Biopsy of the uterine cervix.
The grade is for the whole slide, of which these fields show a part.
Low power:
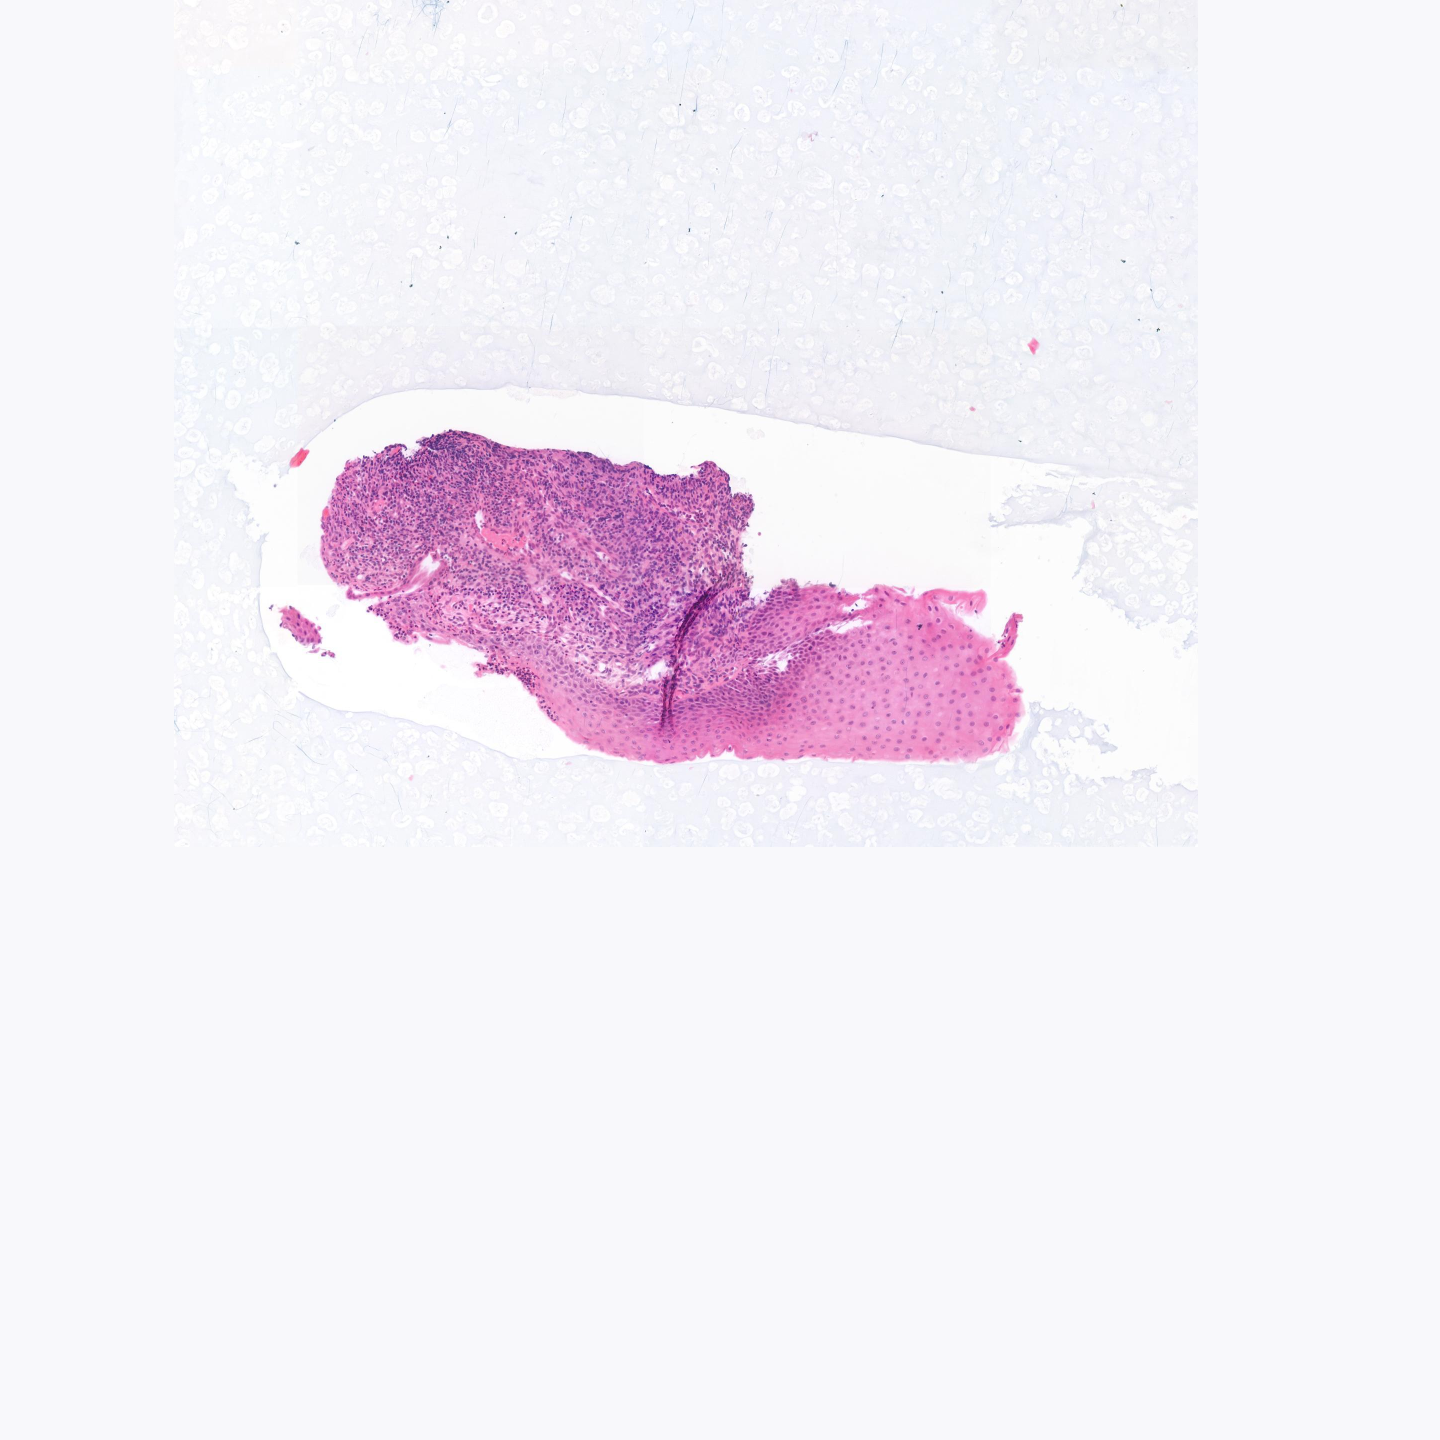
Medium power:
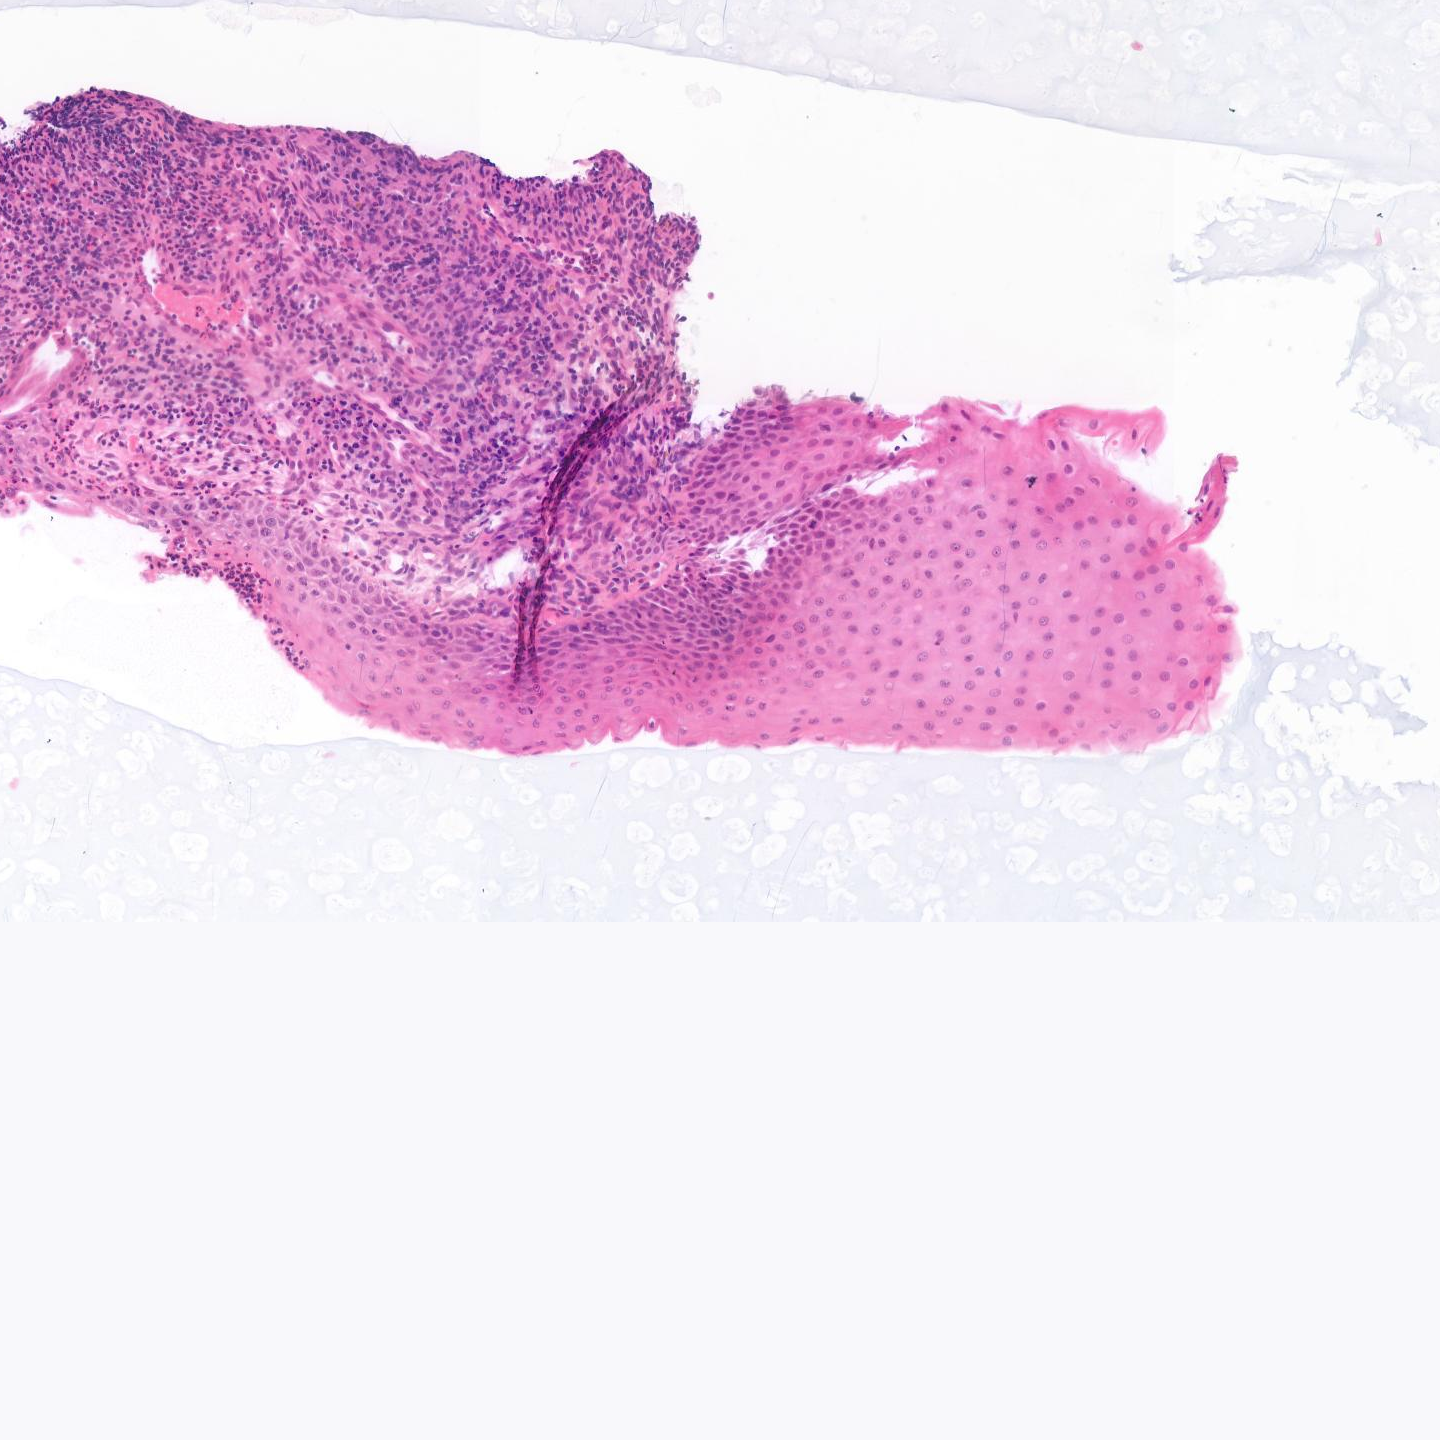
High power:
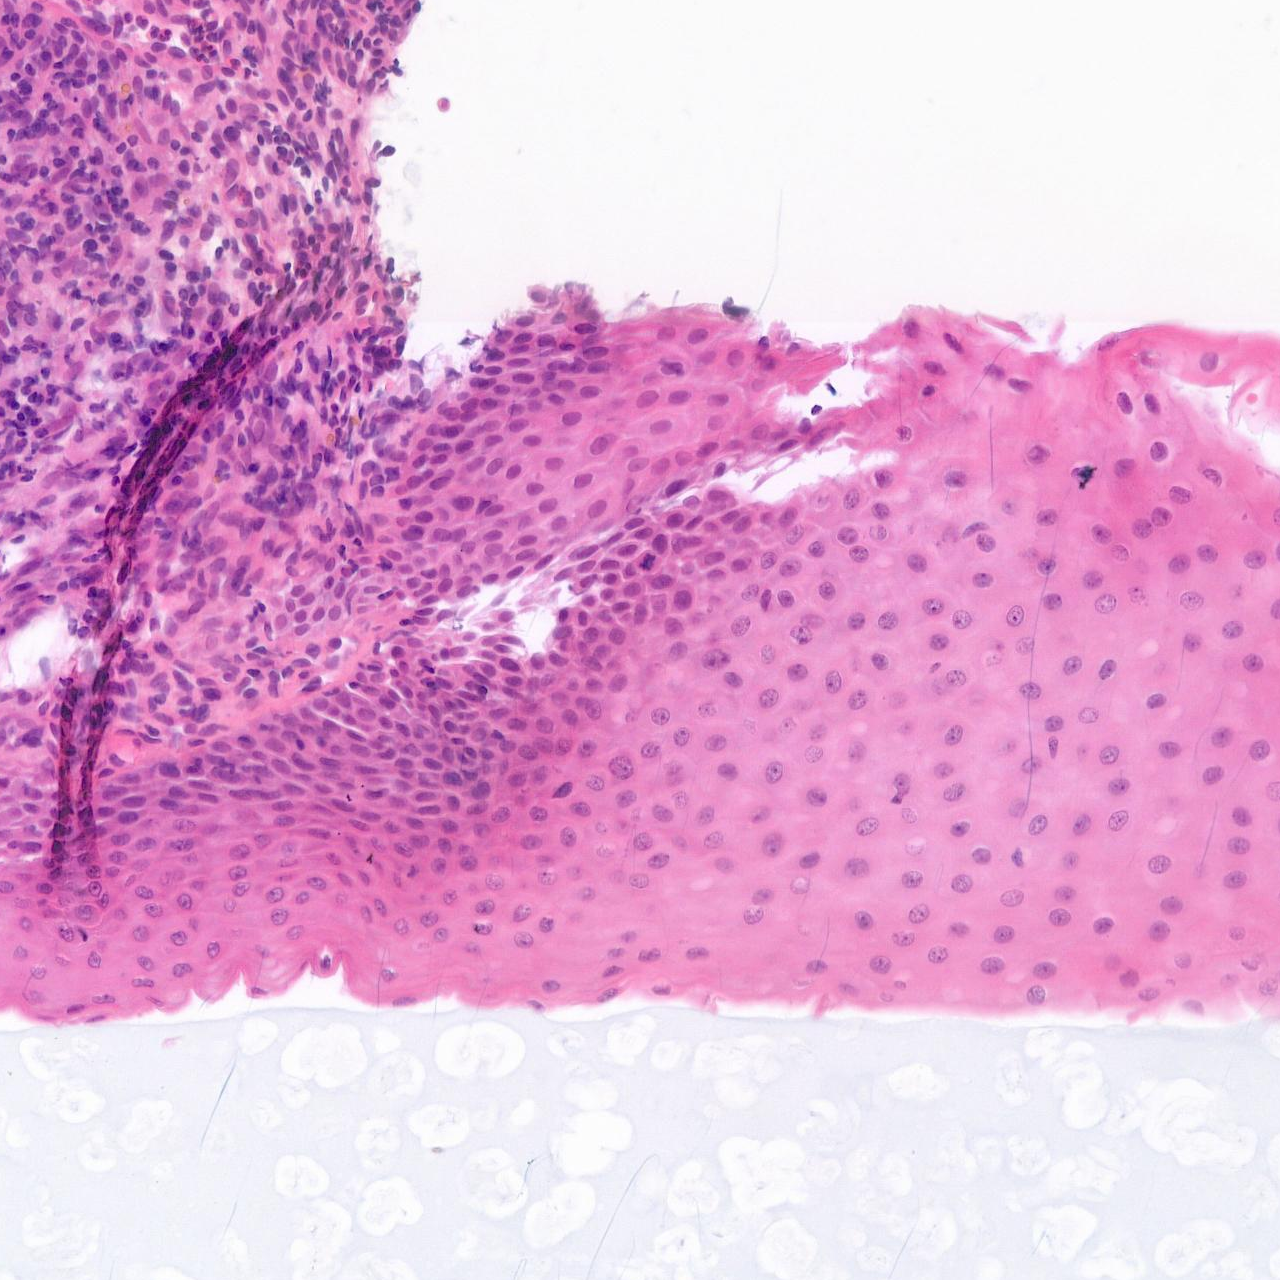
Benign (normal or subnormal).